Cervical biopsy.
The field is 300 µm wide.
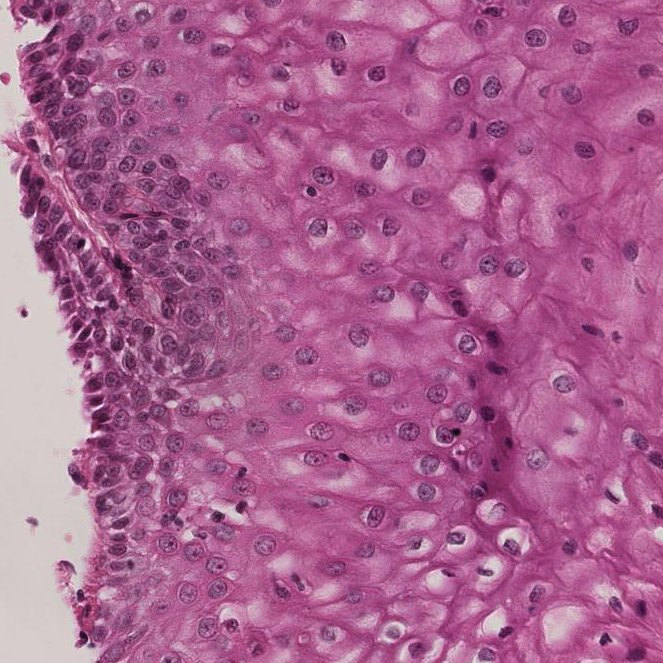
Benign.